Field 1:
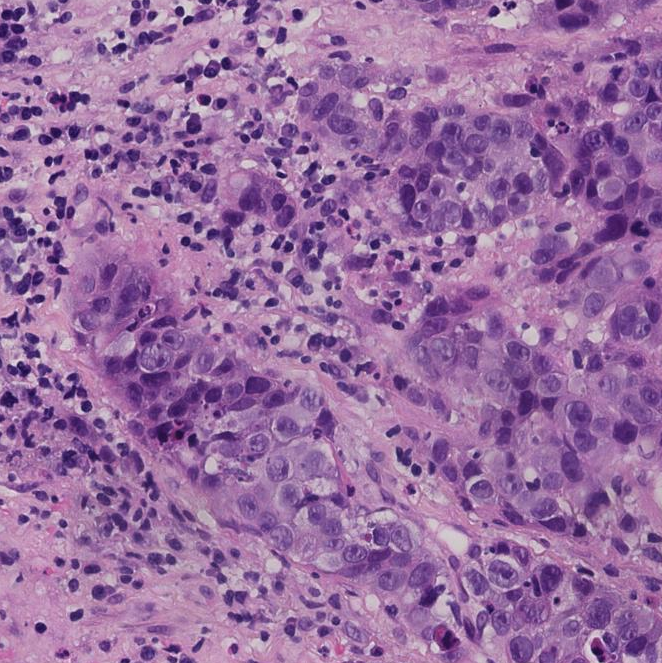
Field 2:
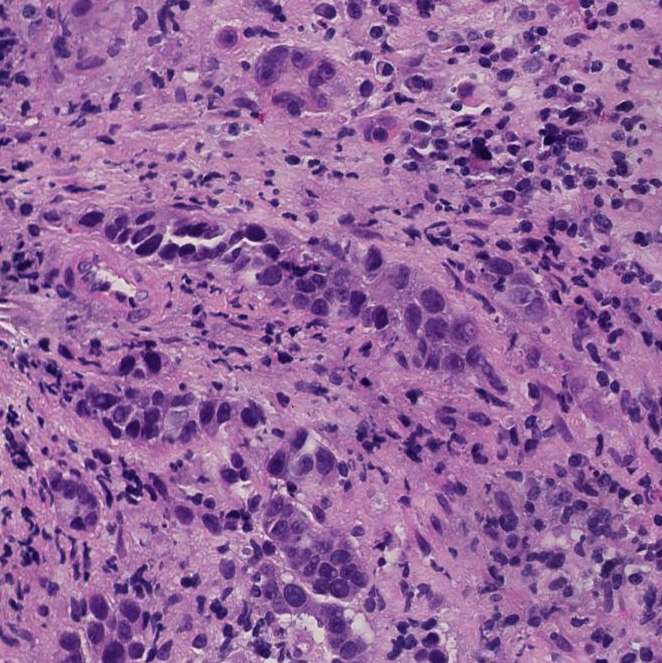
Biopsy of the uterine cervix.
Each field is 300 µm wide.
Field 1: invasive squamous carcinoma.
Field 2: invasive squamous carcinoma.